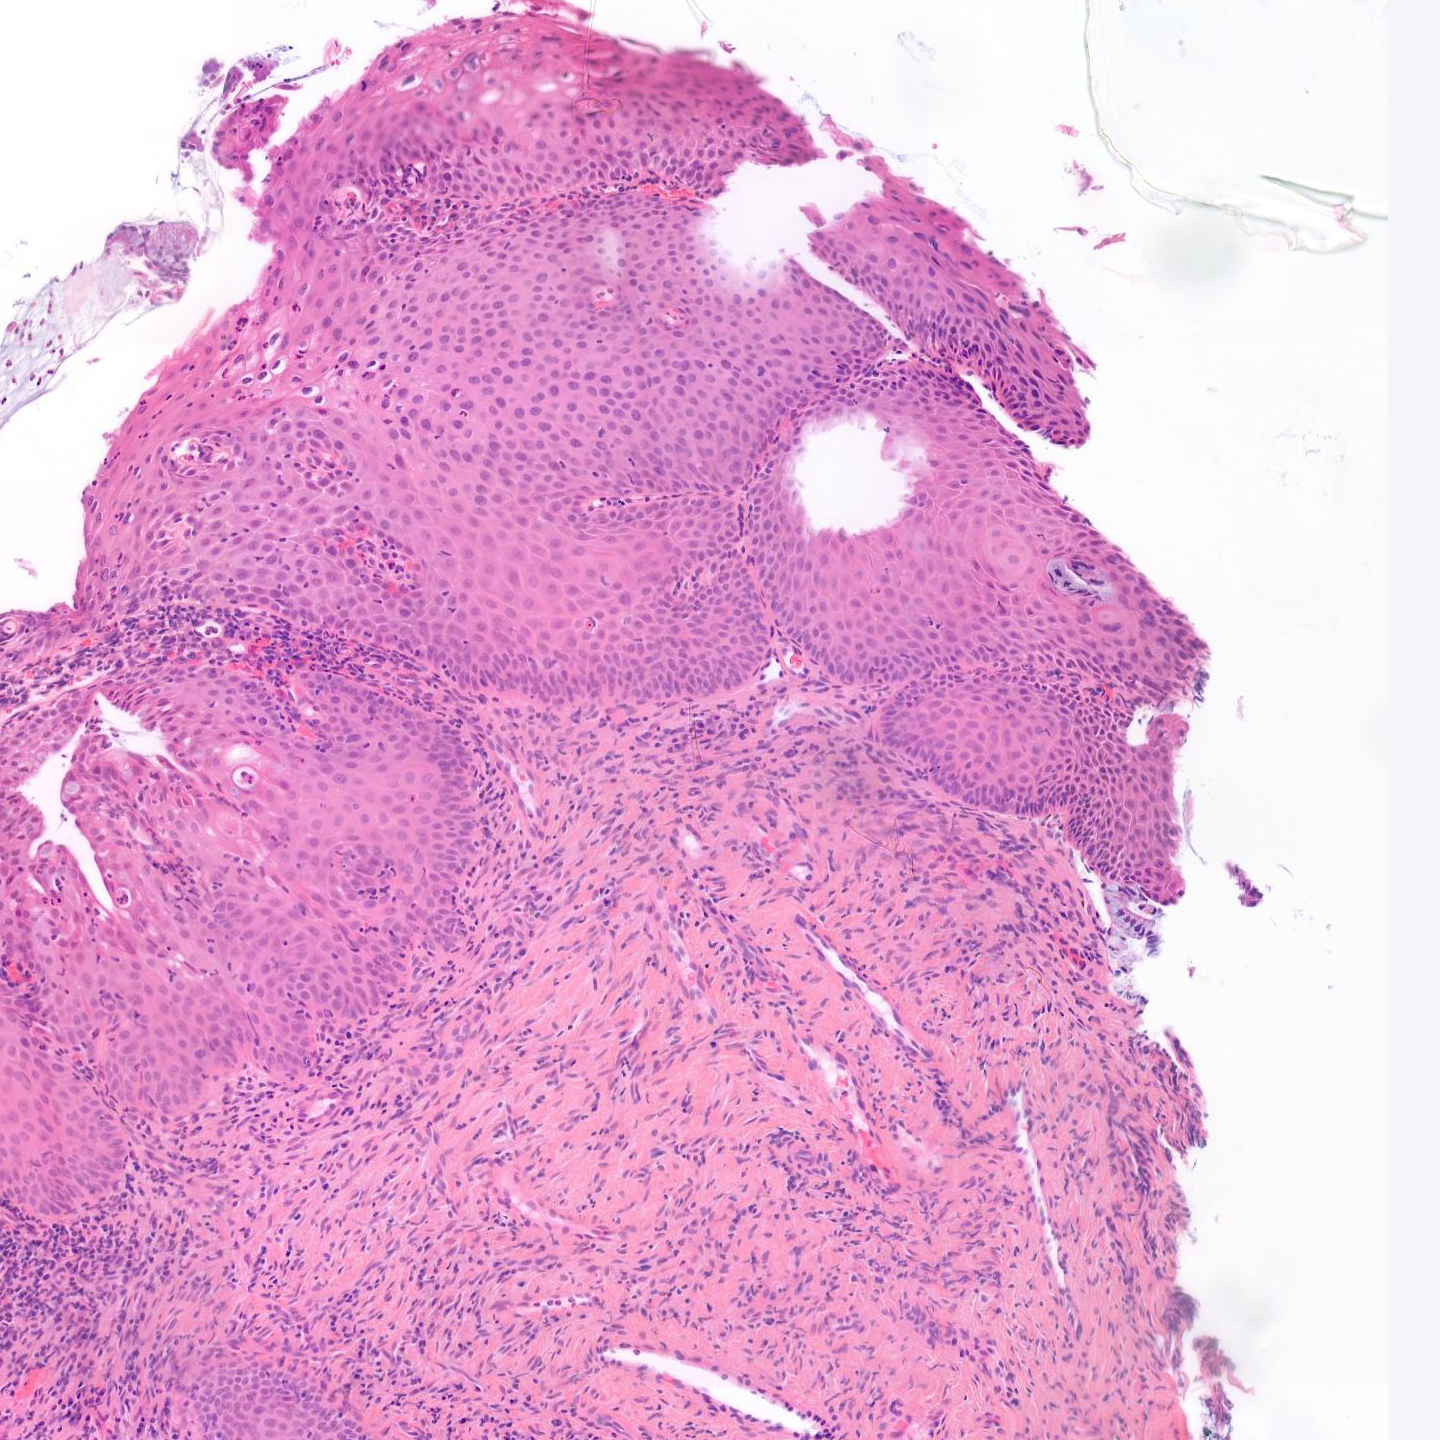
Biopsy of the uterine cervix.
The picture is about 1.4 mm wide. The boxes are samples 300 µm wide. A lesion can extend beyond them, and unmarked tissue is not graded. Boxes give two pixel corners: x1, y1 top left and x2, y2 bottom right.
Benign: x1=377 y1=547 x2=687 y2=856; x1=795 y1=635 x2=1105 y2=944